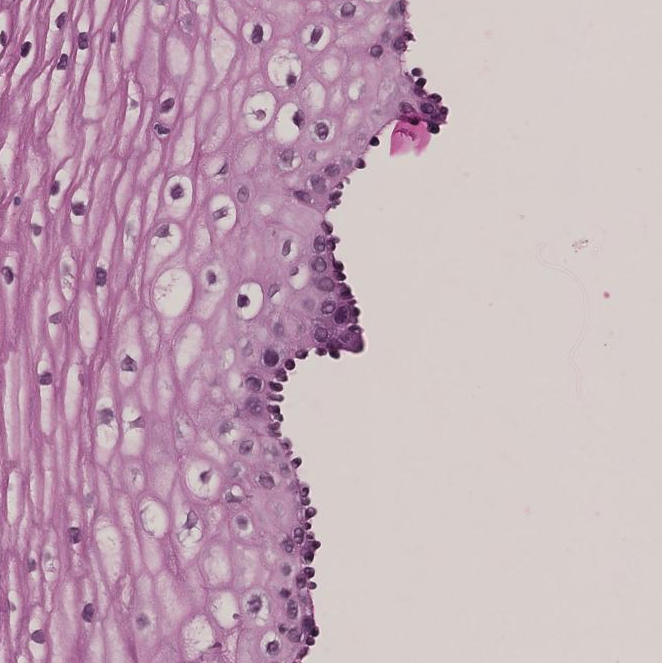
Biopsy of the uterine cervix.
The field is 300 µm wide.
Benign (normal or subnormal).